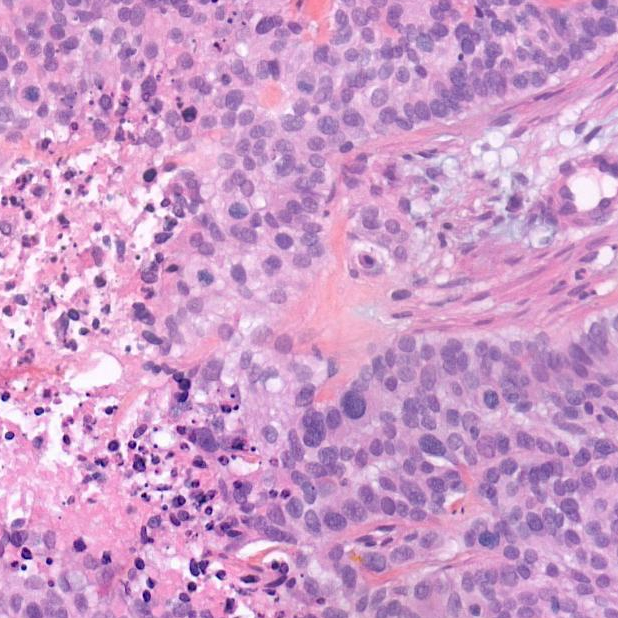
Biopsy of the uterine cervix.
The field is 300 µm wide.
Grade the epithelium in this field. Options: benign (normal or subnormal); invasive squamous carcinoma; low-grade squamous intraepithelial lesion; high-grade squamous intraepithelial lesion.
Invasive squamous carcinoma.